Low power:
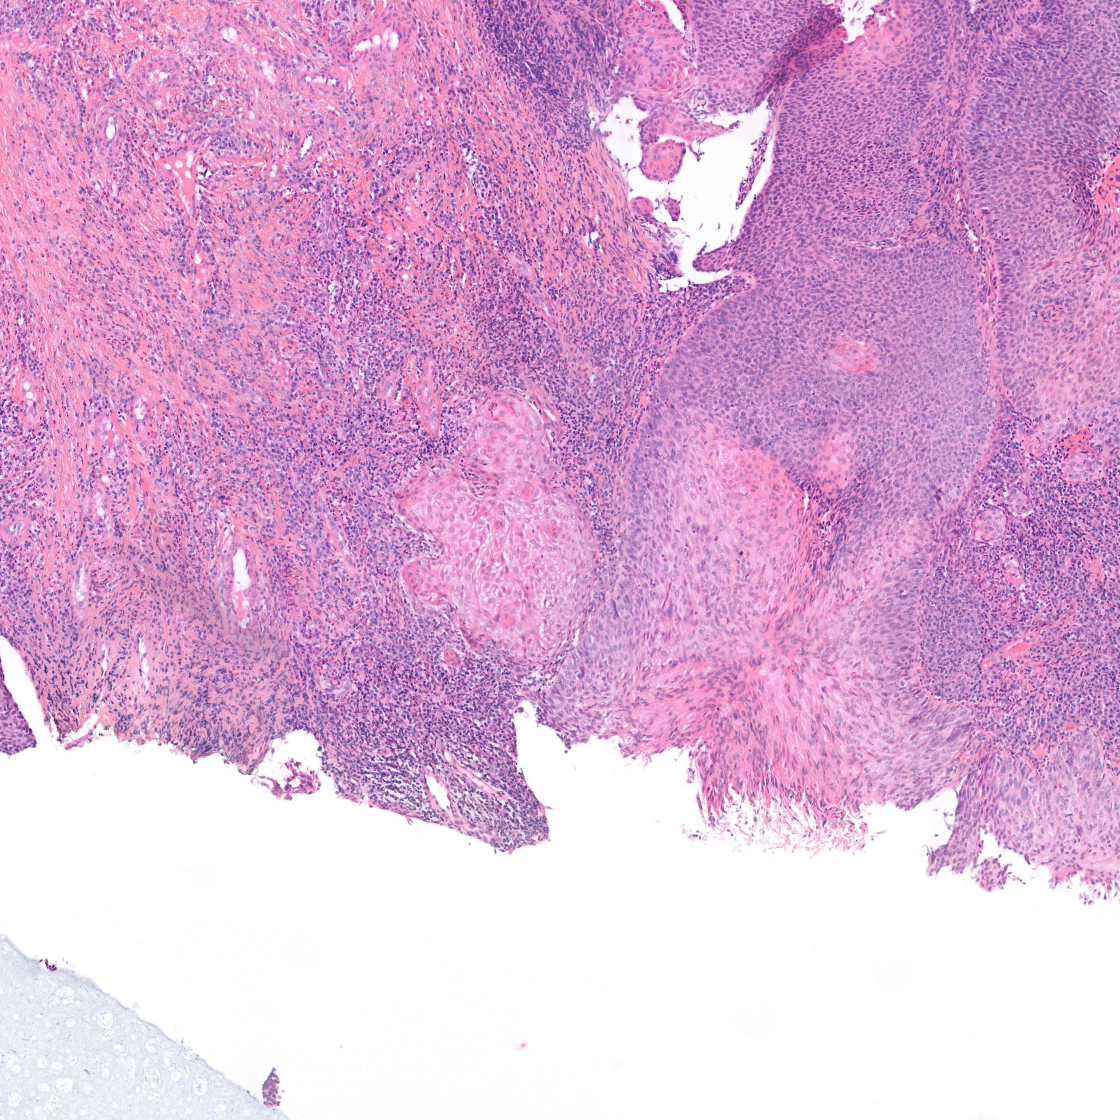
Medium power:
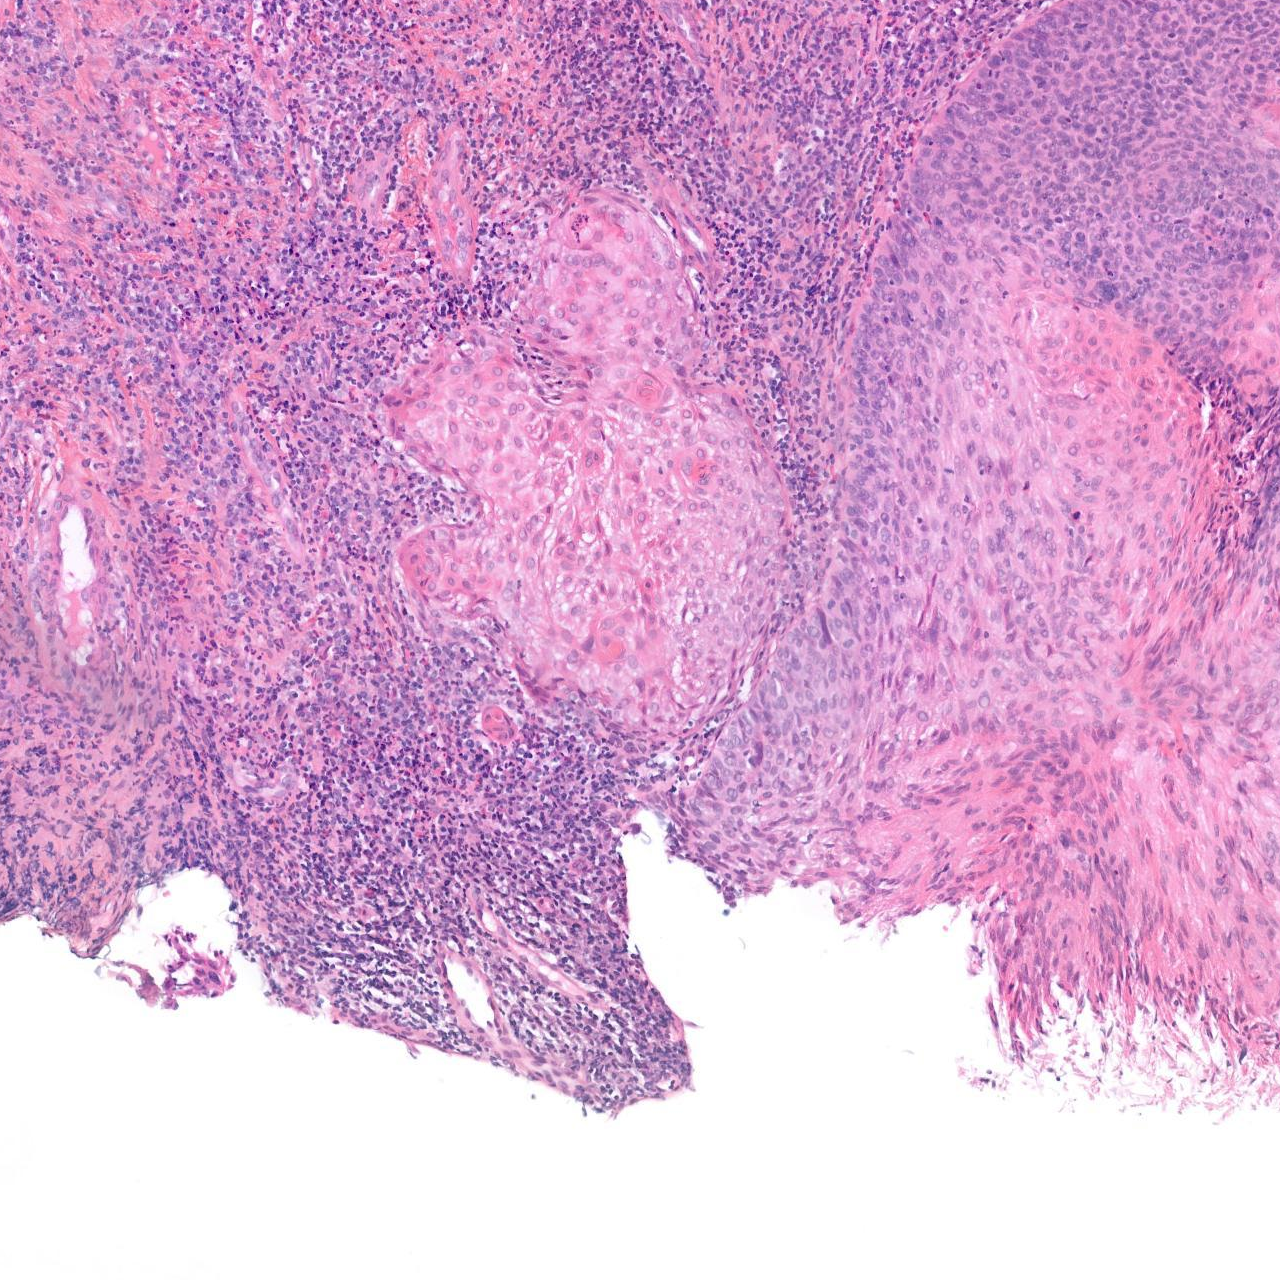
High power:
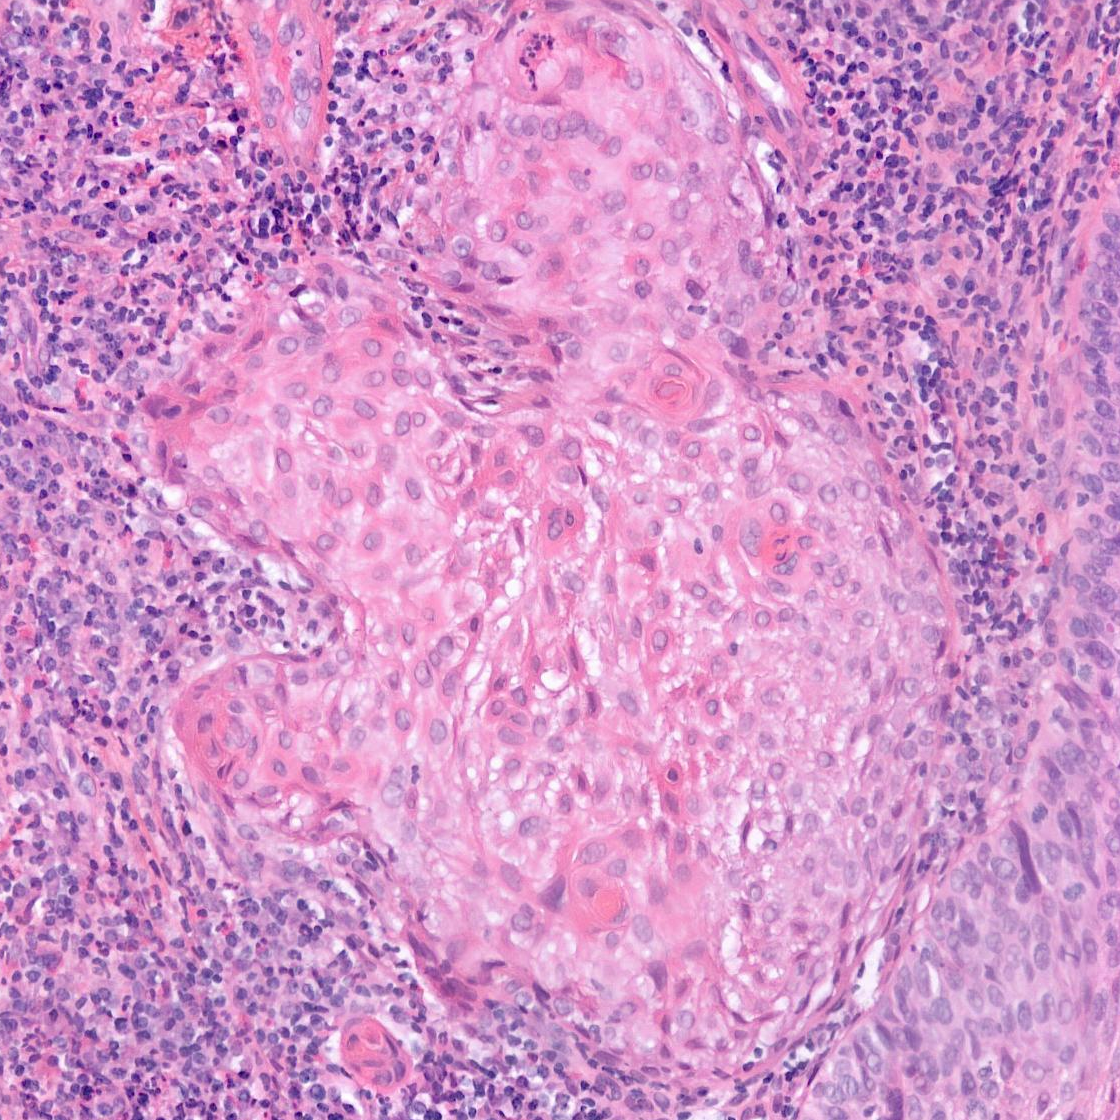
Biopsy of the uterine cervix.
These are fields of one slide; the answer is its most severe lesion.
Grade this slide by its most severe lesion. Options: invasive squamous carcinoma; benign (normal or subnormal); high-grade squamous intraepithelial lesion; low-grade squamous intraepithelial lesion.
Invasive squamous carcinoma.